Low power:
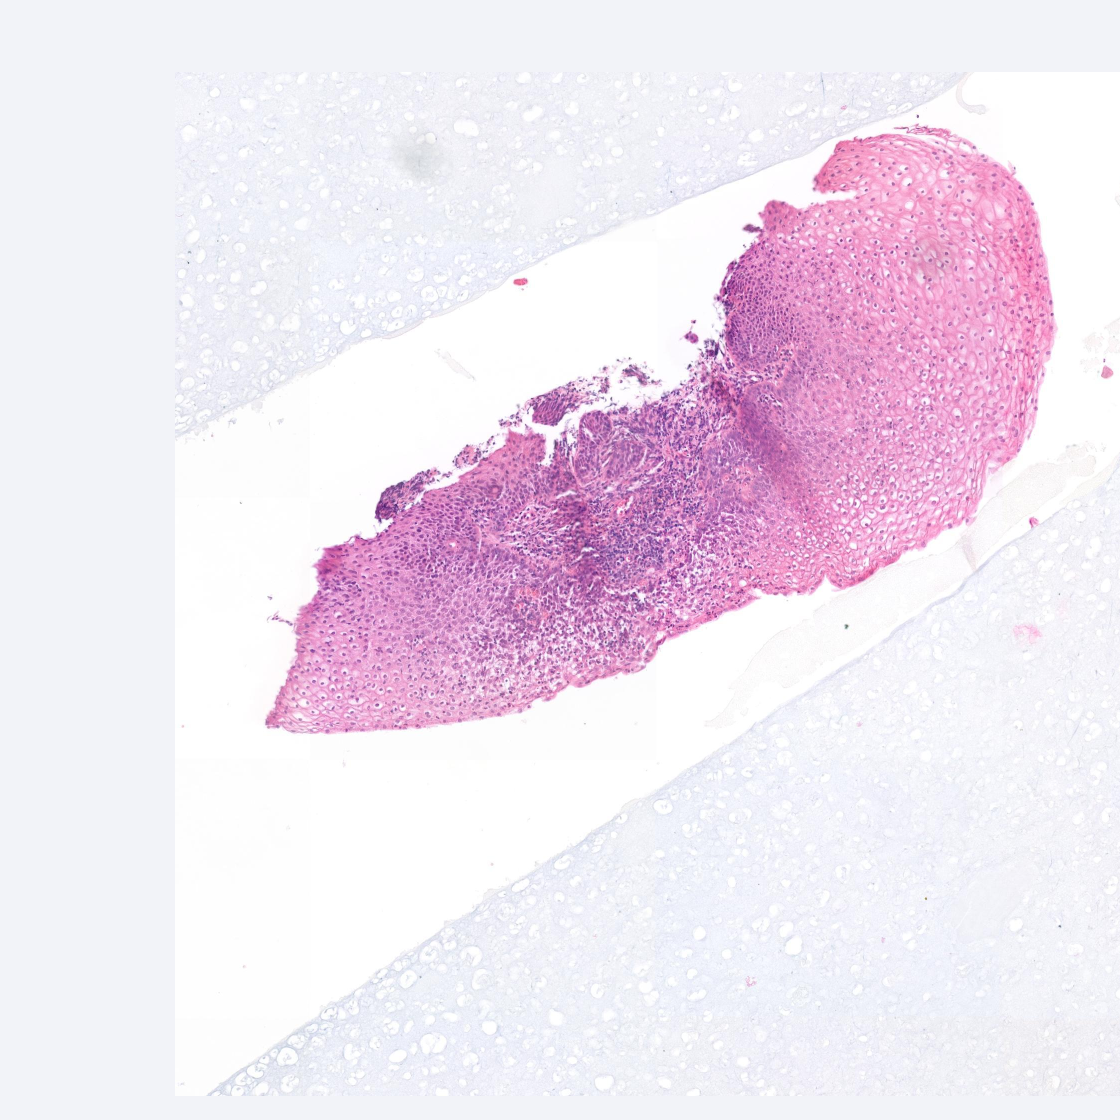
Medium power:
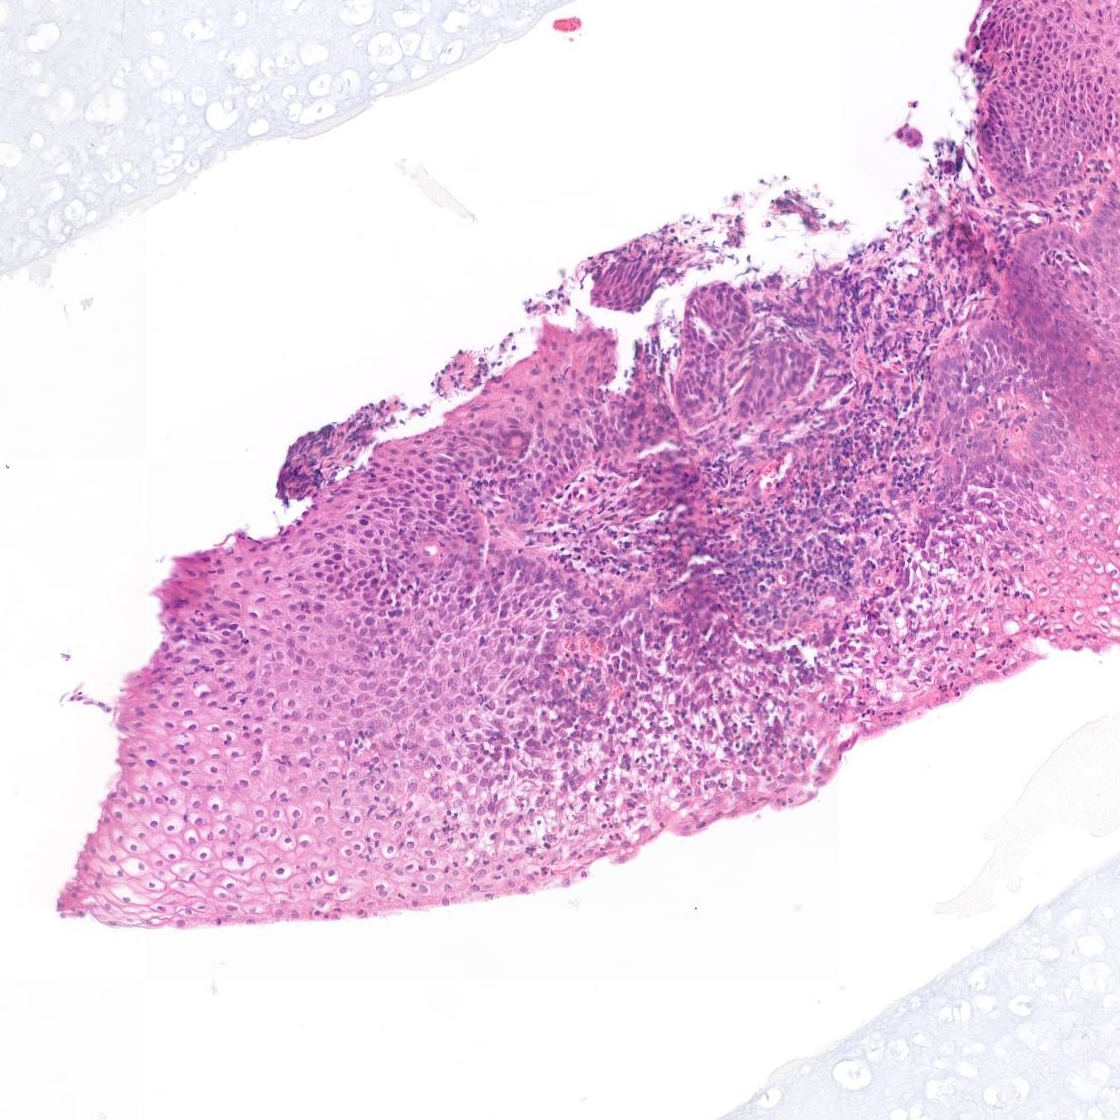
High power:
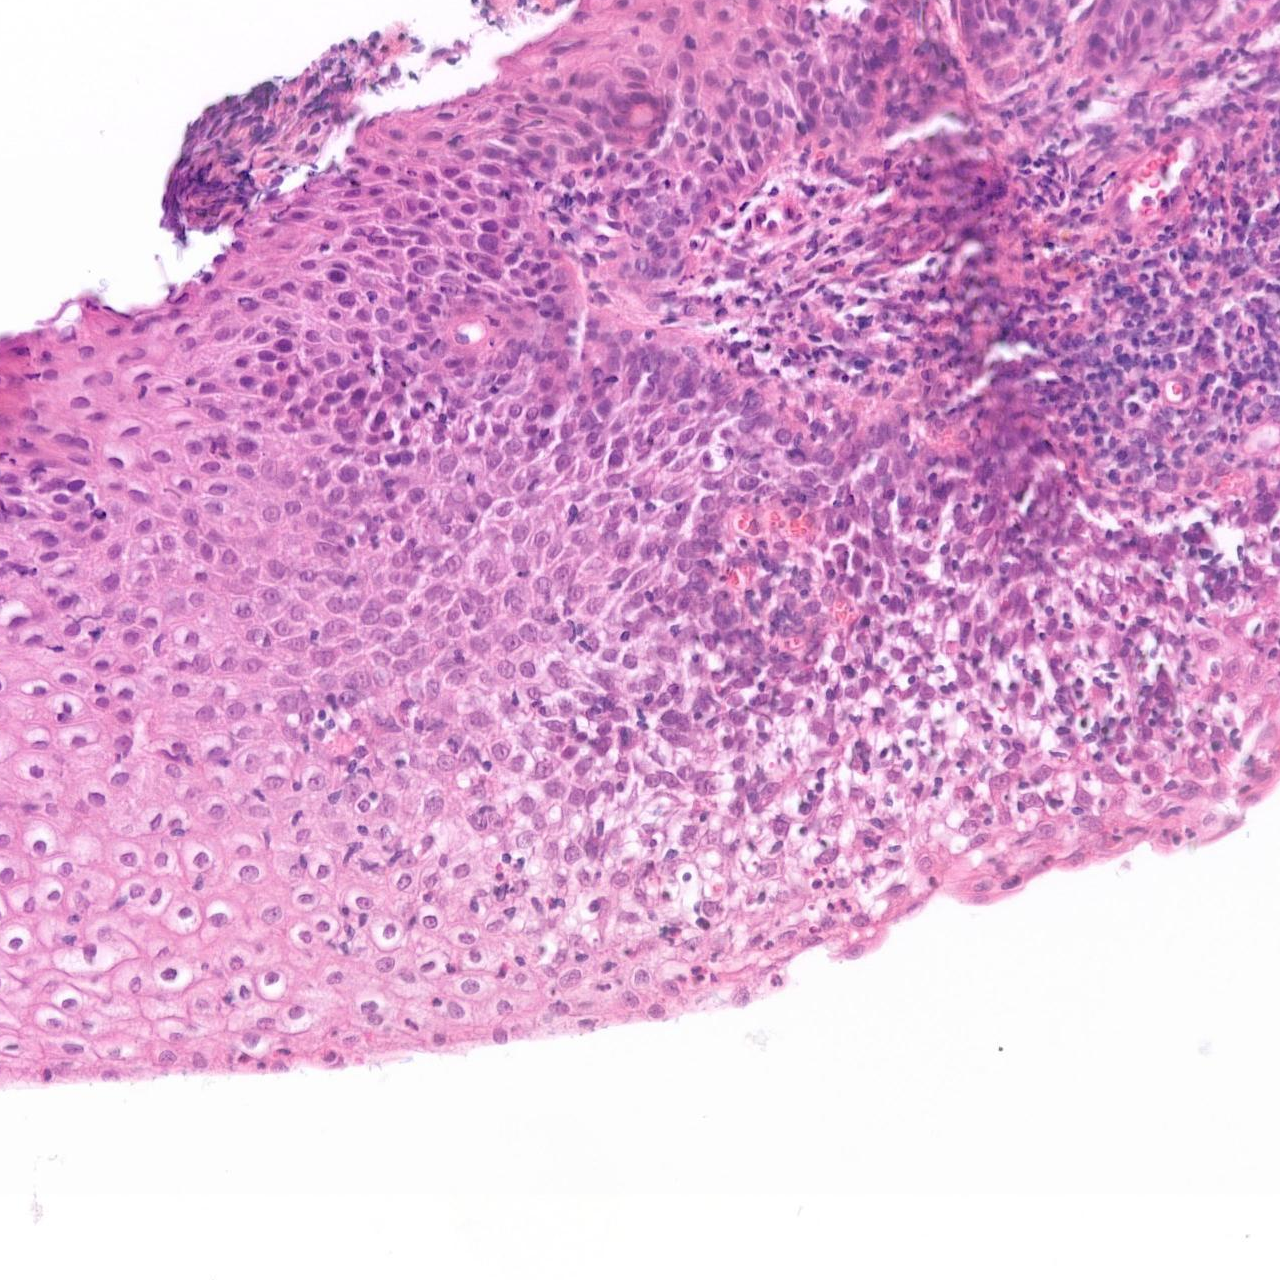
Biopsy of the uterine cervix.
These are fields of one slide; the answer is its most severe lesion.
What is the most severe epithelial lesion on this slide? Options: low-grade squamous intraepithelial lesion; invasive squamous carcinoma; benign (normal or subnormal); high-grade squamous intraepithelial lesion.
Low-grade squamous intraepithelial lesion.